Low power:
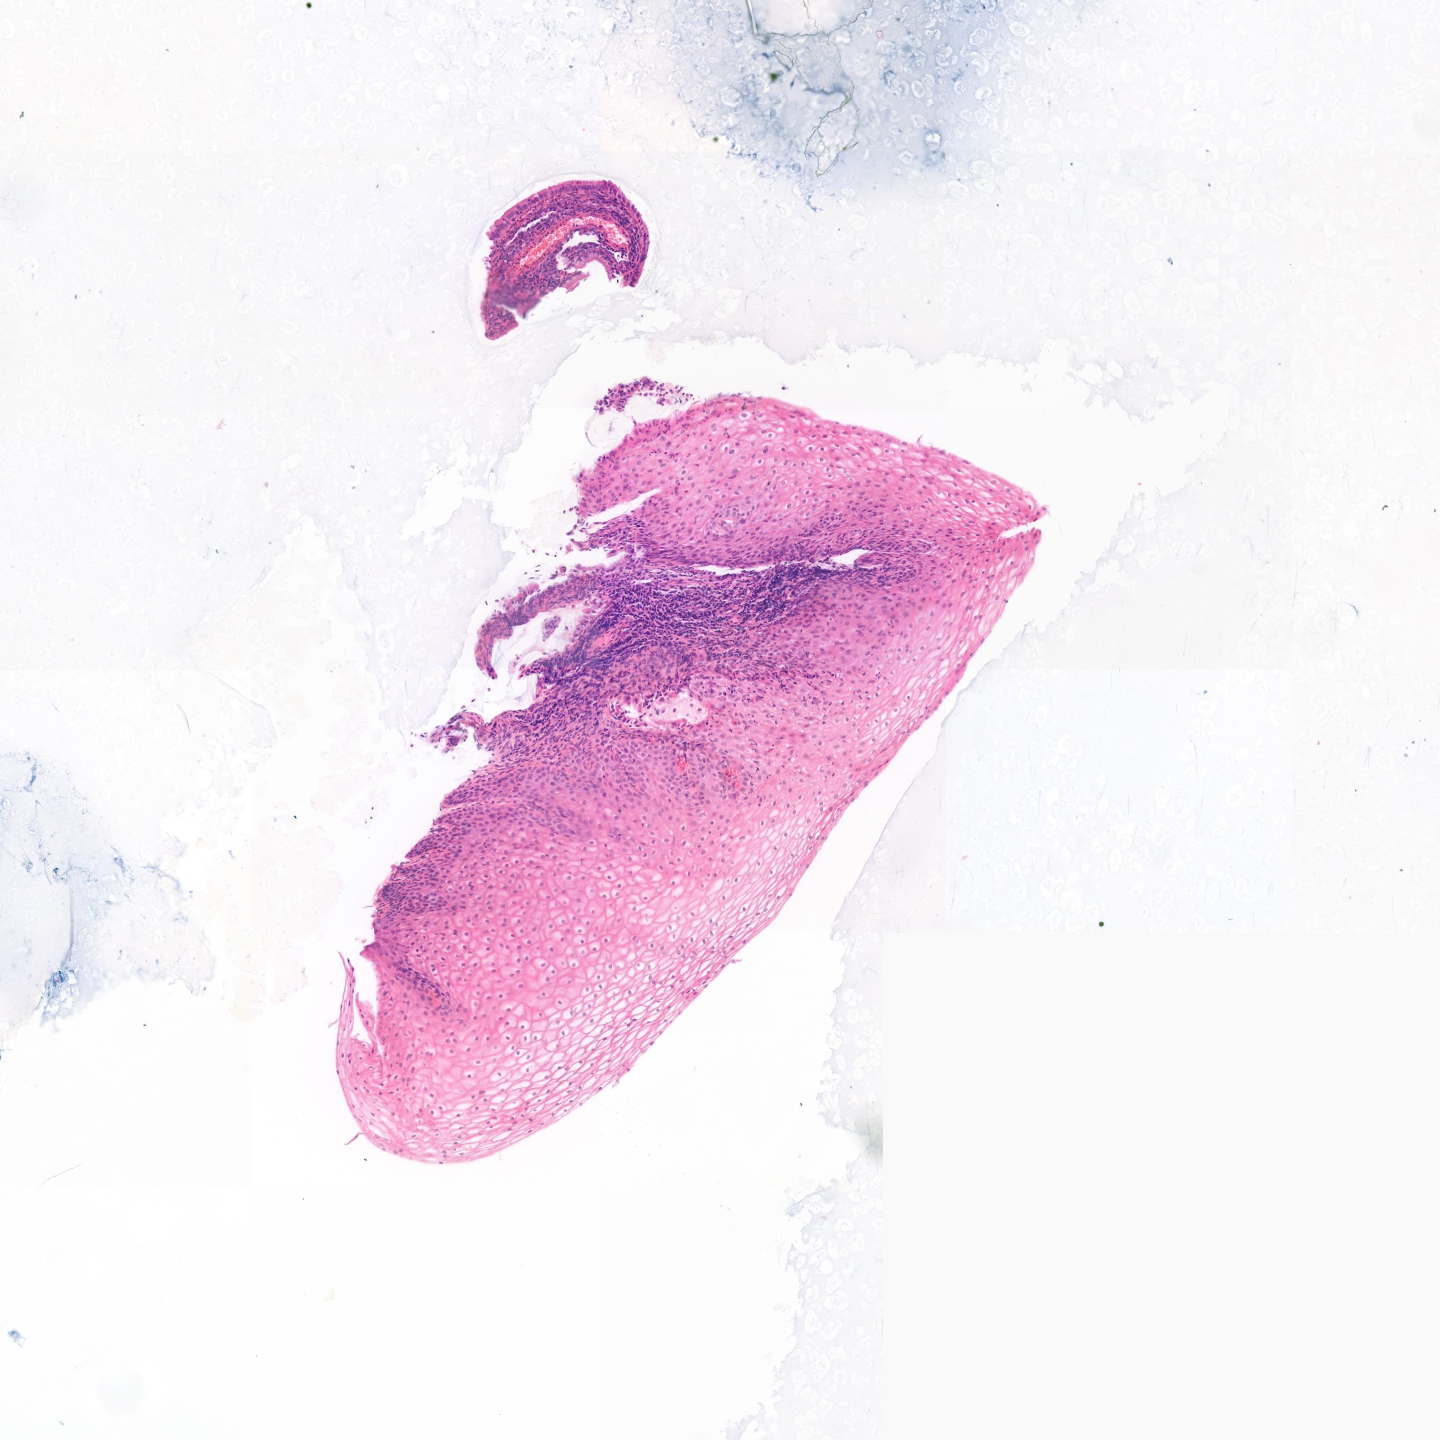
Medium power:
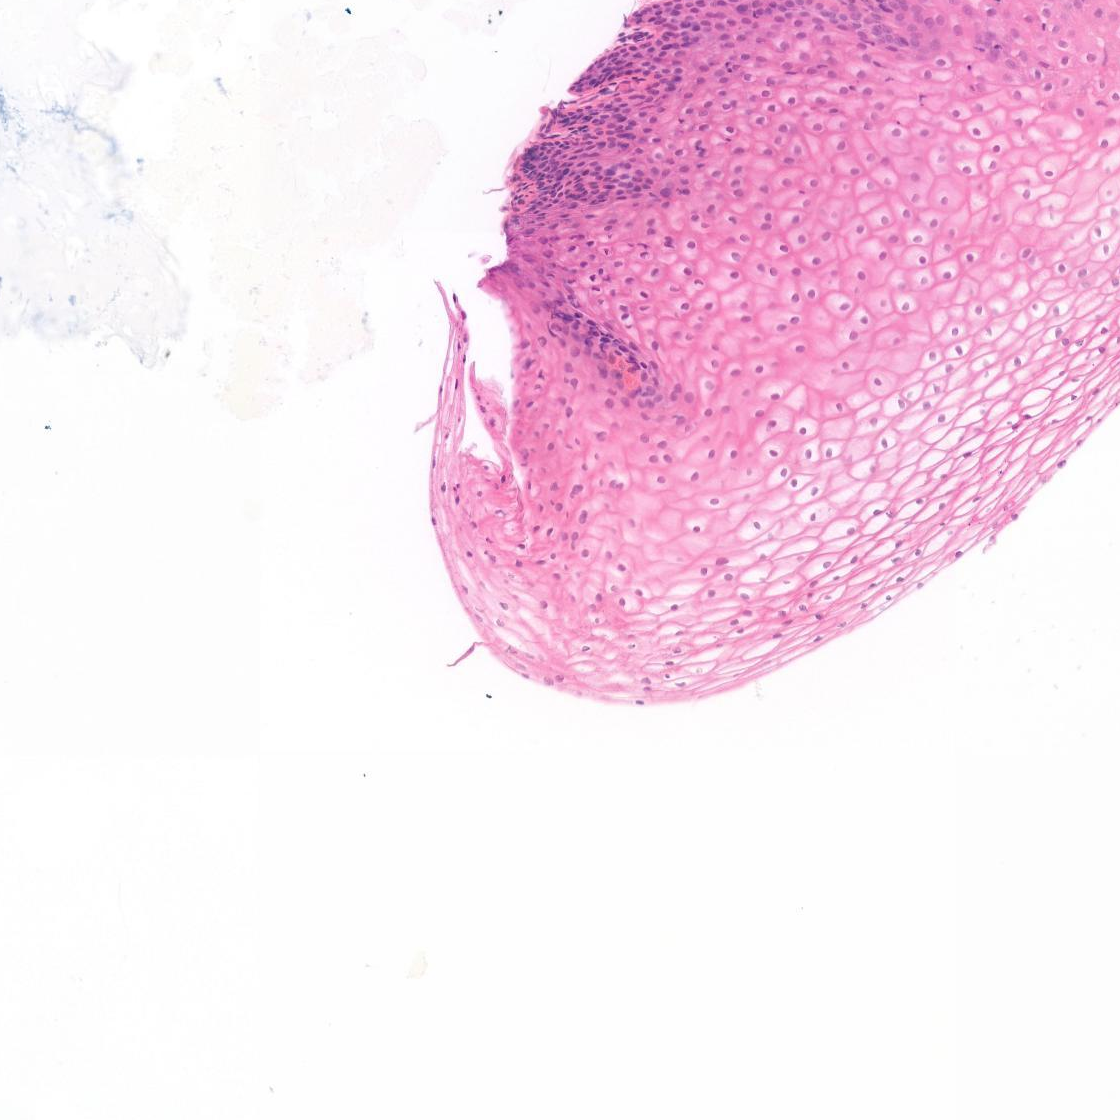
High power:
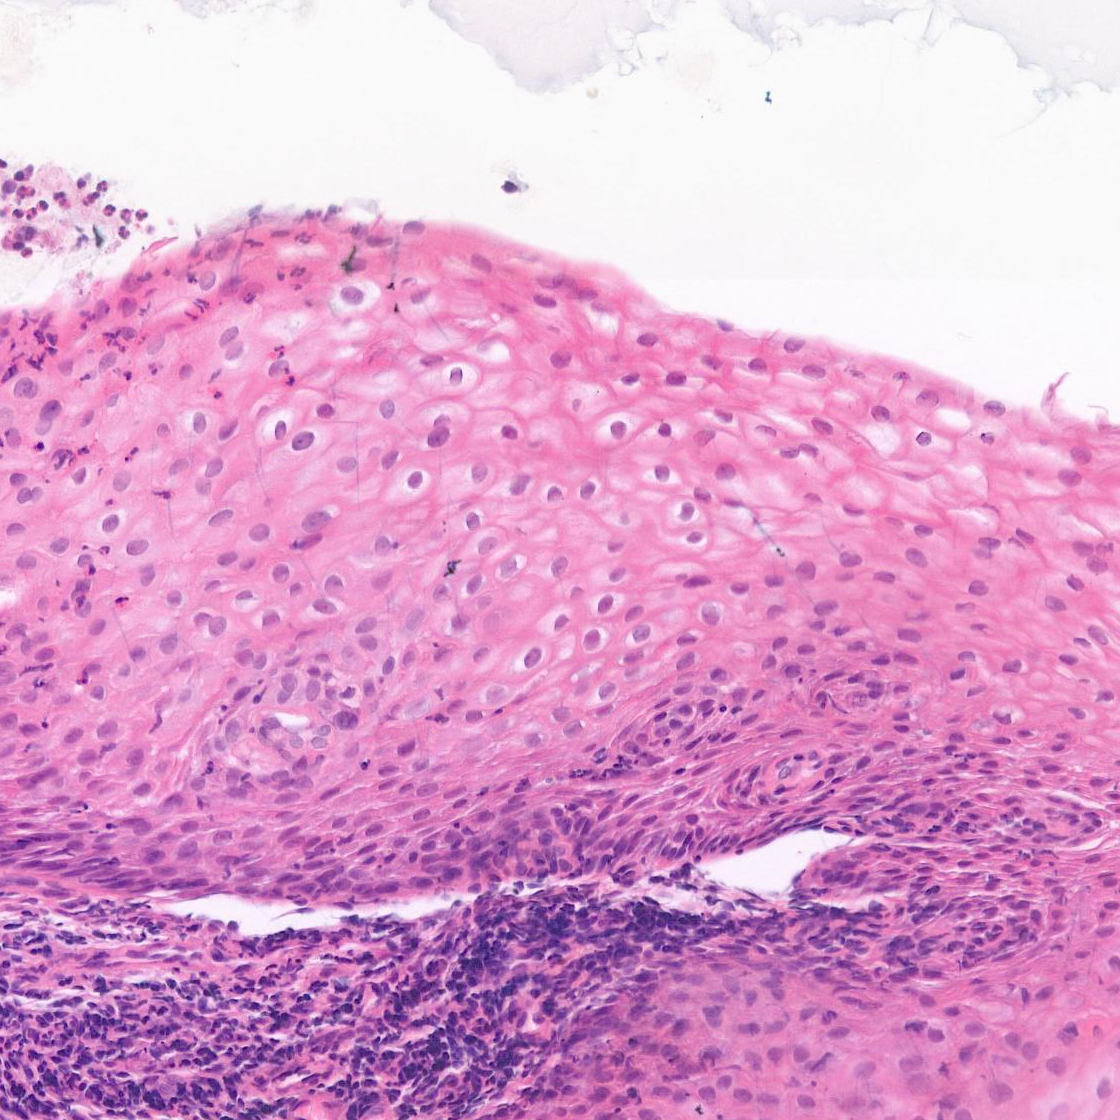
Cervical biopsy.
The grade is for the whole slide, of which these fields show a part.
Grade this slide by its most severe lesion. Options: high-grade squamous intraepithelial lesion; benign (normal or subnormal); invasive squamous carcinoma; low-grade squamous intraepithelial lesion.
Benign (normal or subnormal).